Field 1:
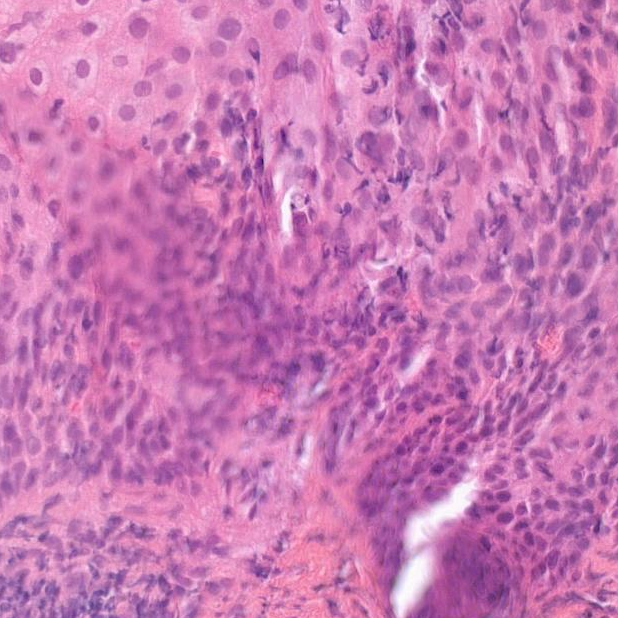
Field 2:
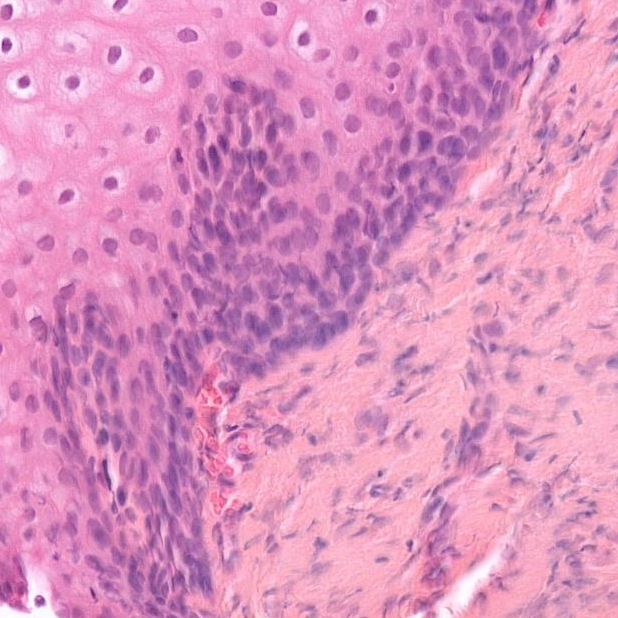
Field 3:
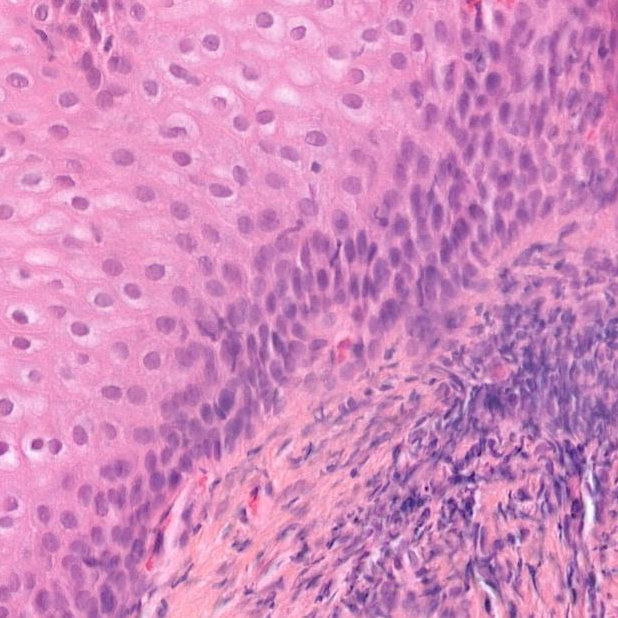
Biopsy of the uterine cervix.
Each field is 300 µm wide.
Field 1: benign.
Field 2: benign.
Field 3: benign.